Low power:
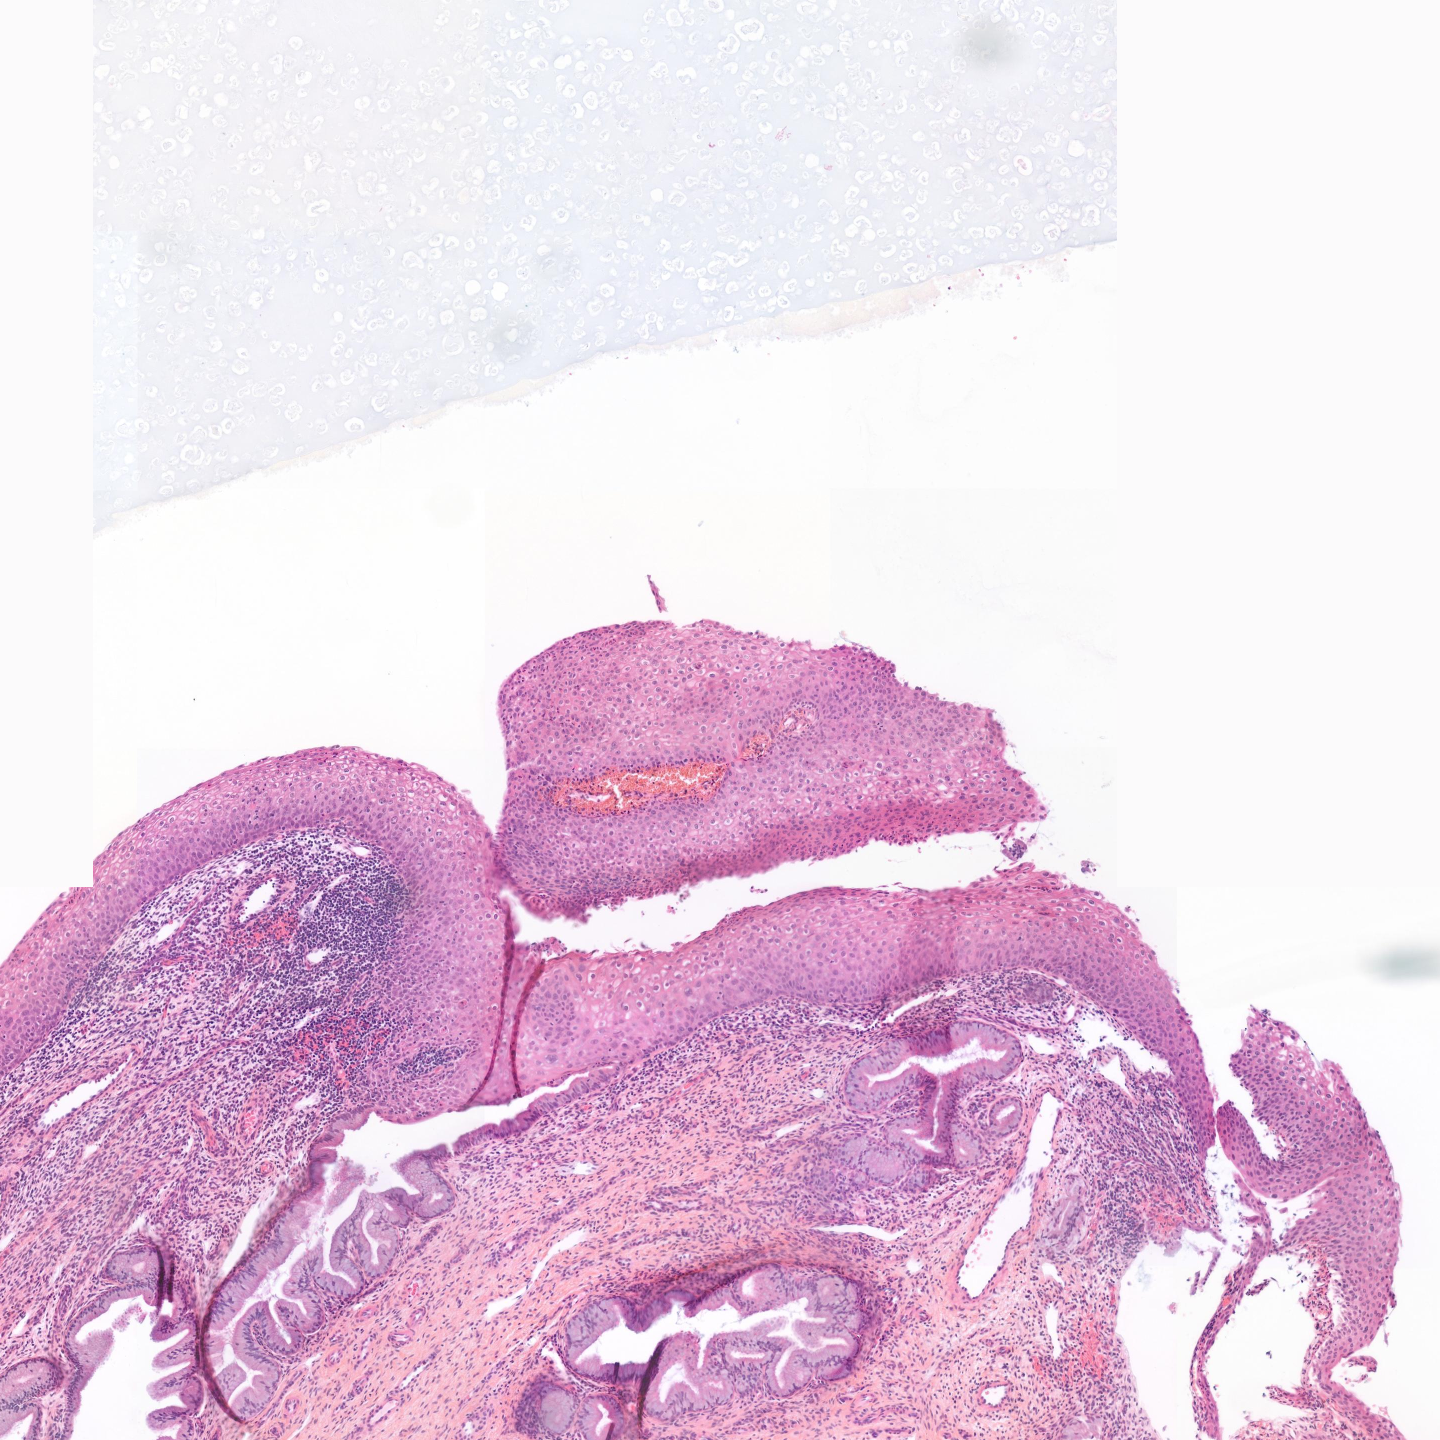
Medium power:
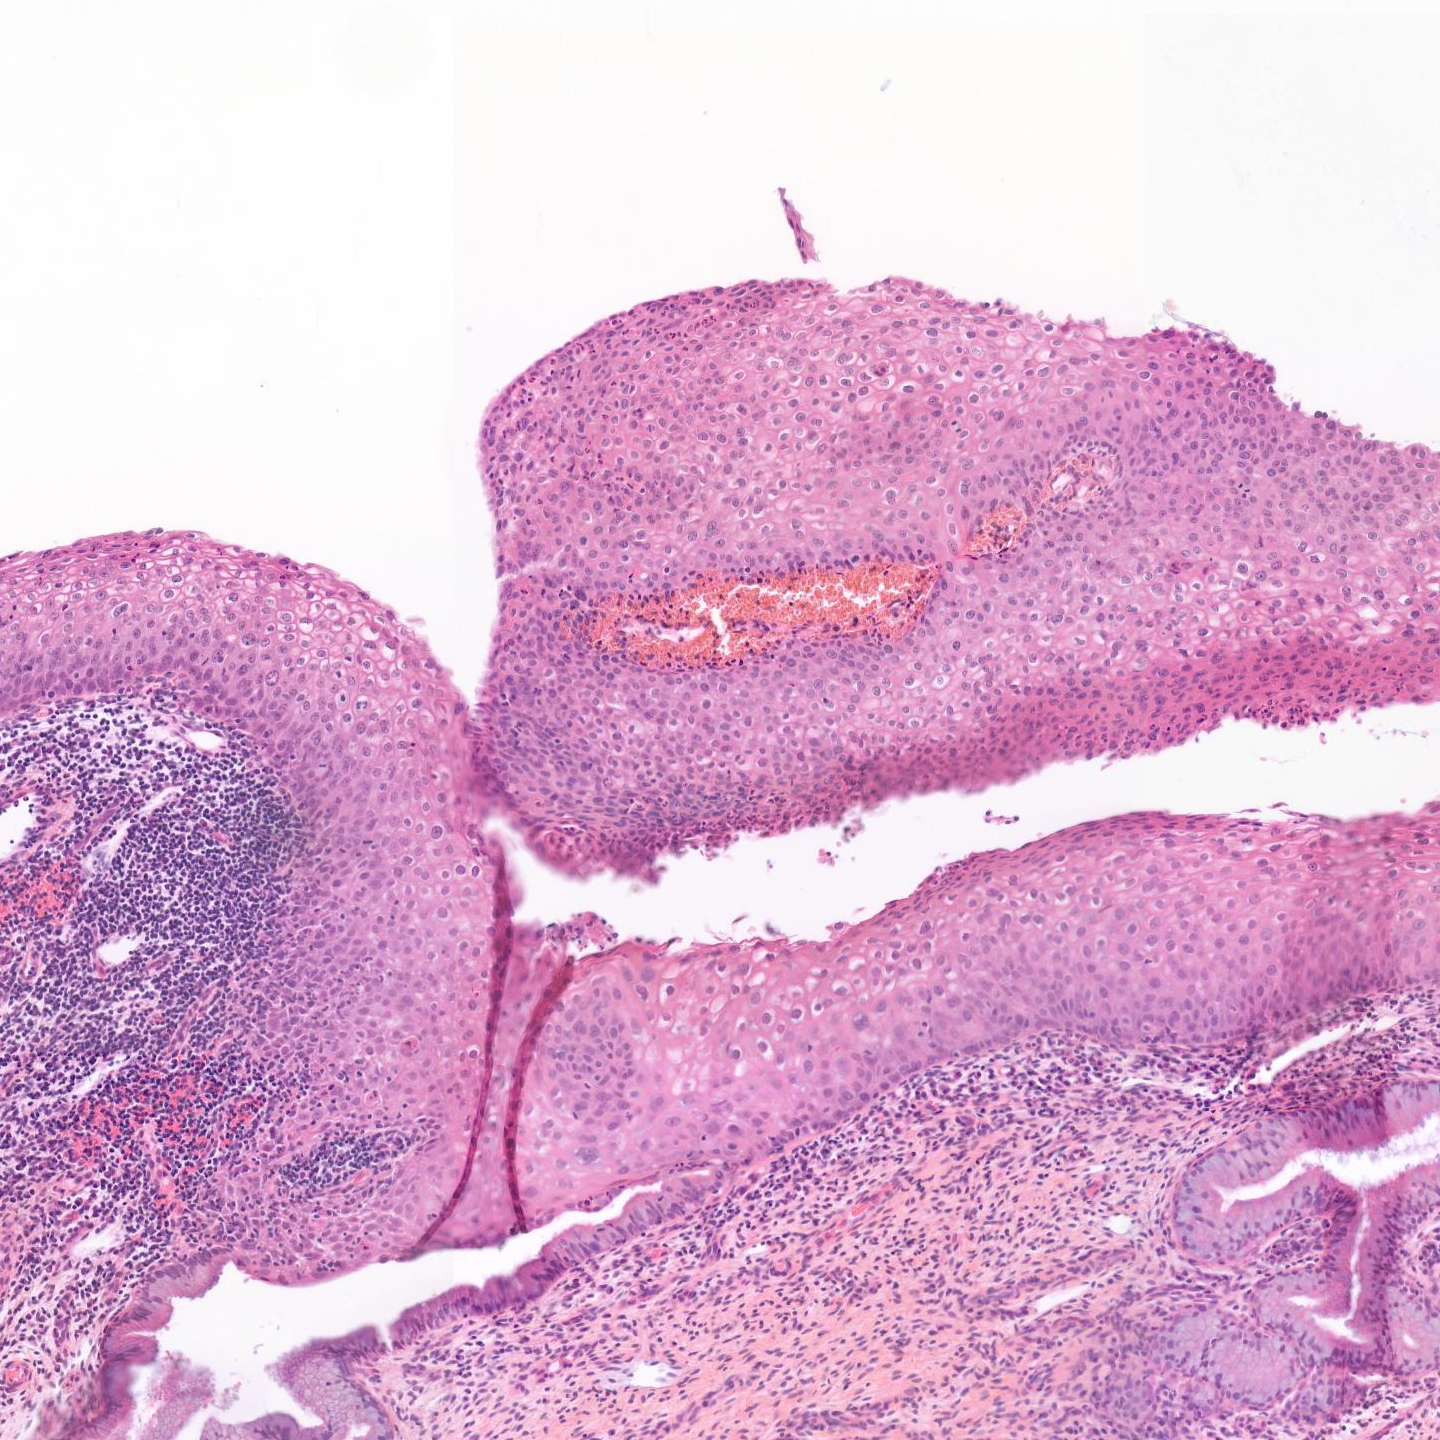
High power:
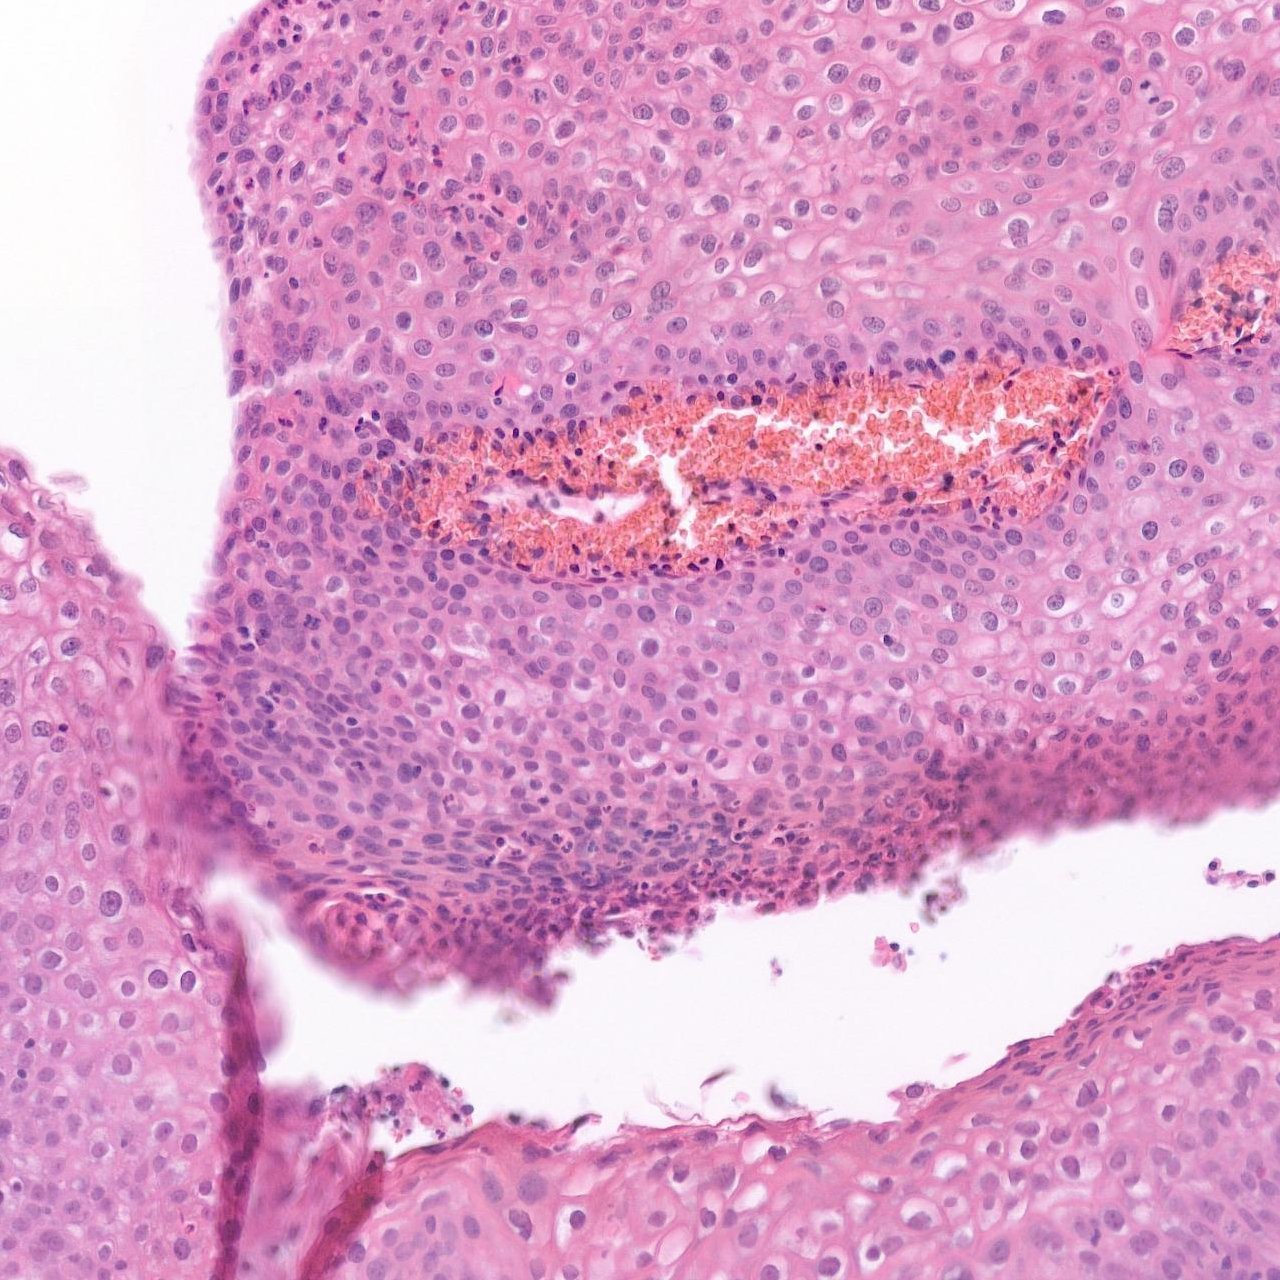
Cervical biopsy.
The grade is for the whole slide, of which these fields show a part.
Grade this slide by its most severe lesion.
Most severe finding on the slide: HSIL (high-grade squamous intraepithelial lesion).